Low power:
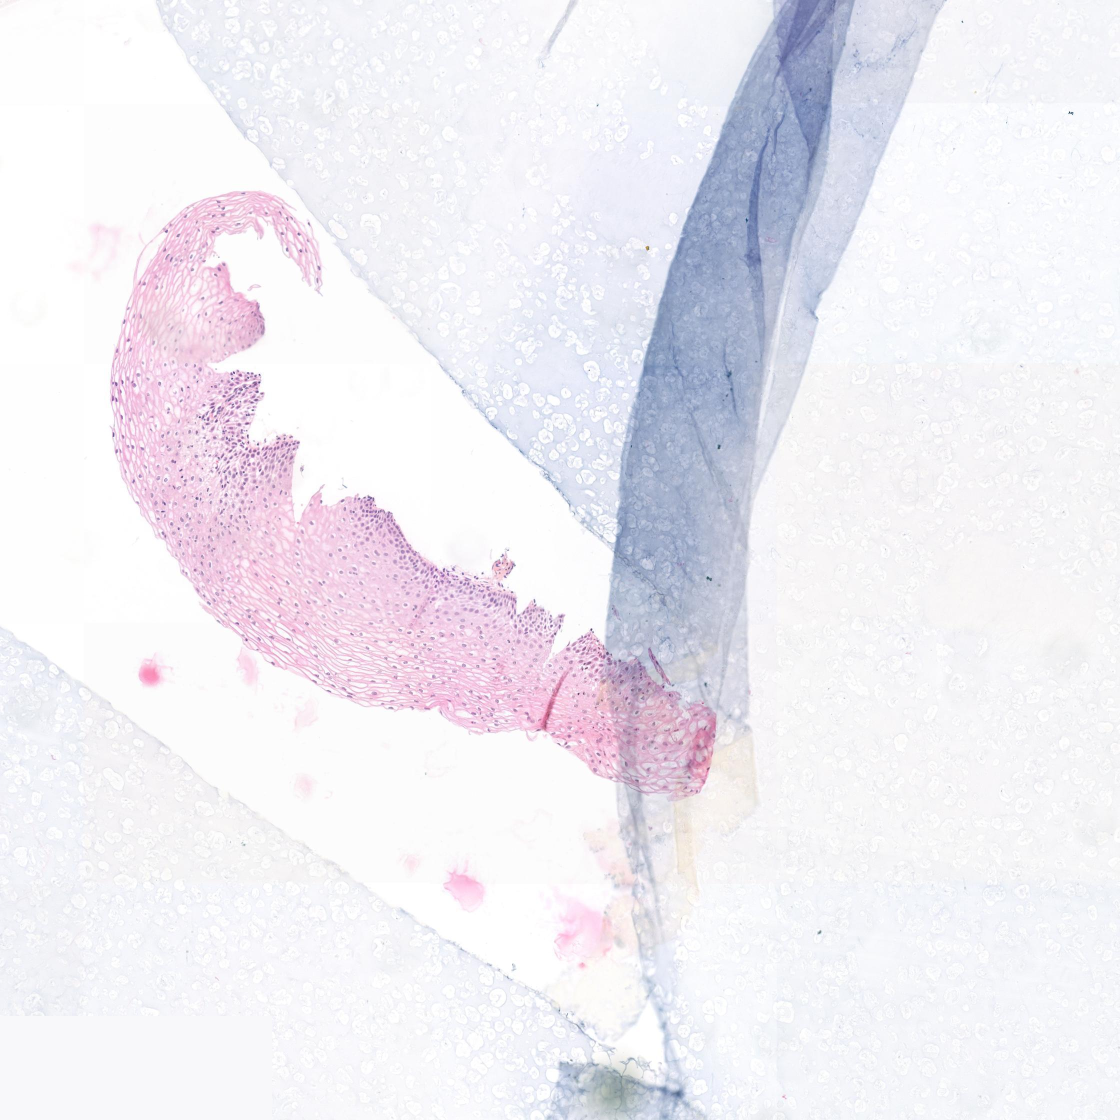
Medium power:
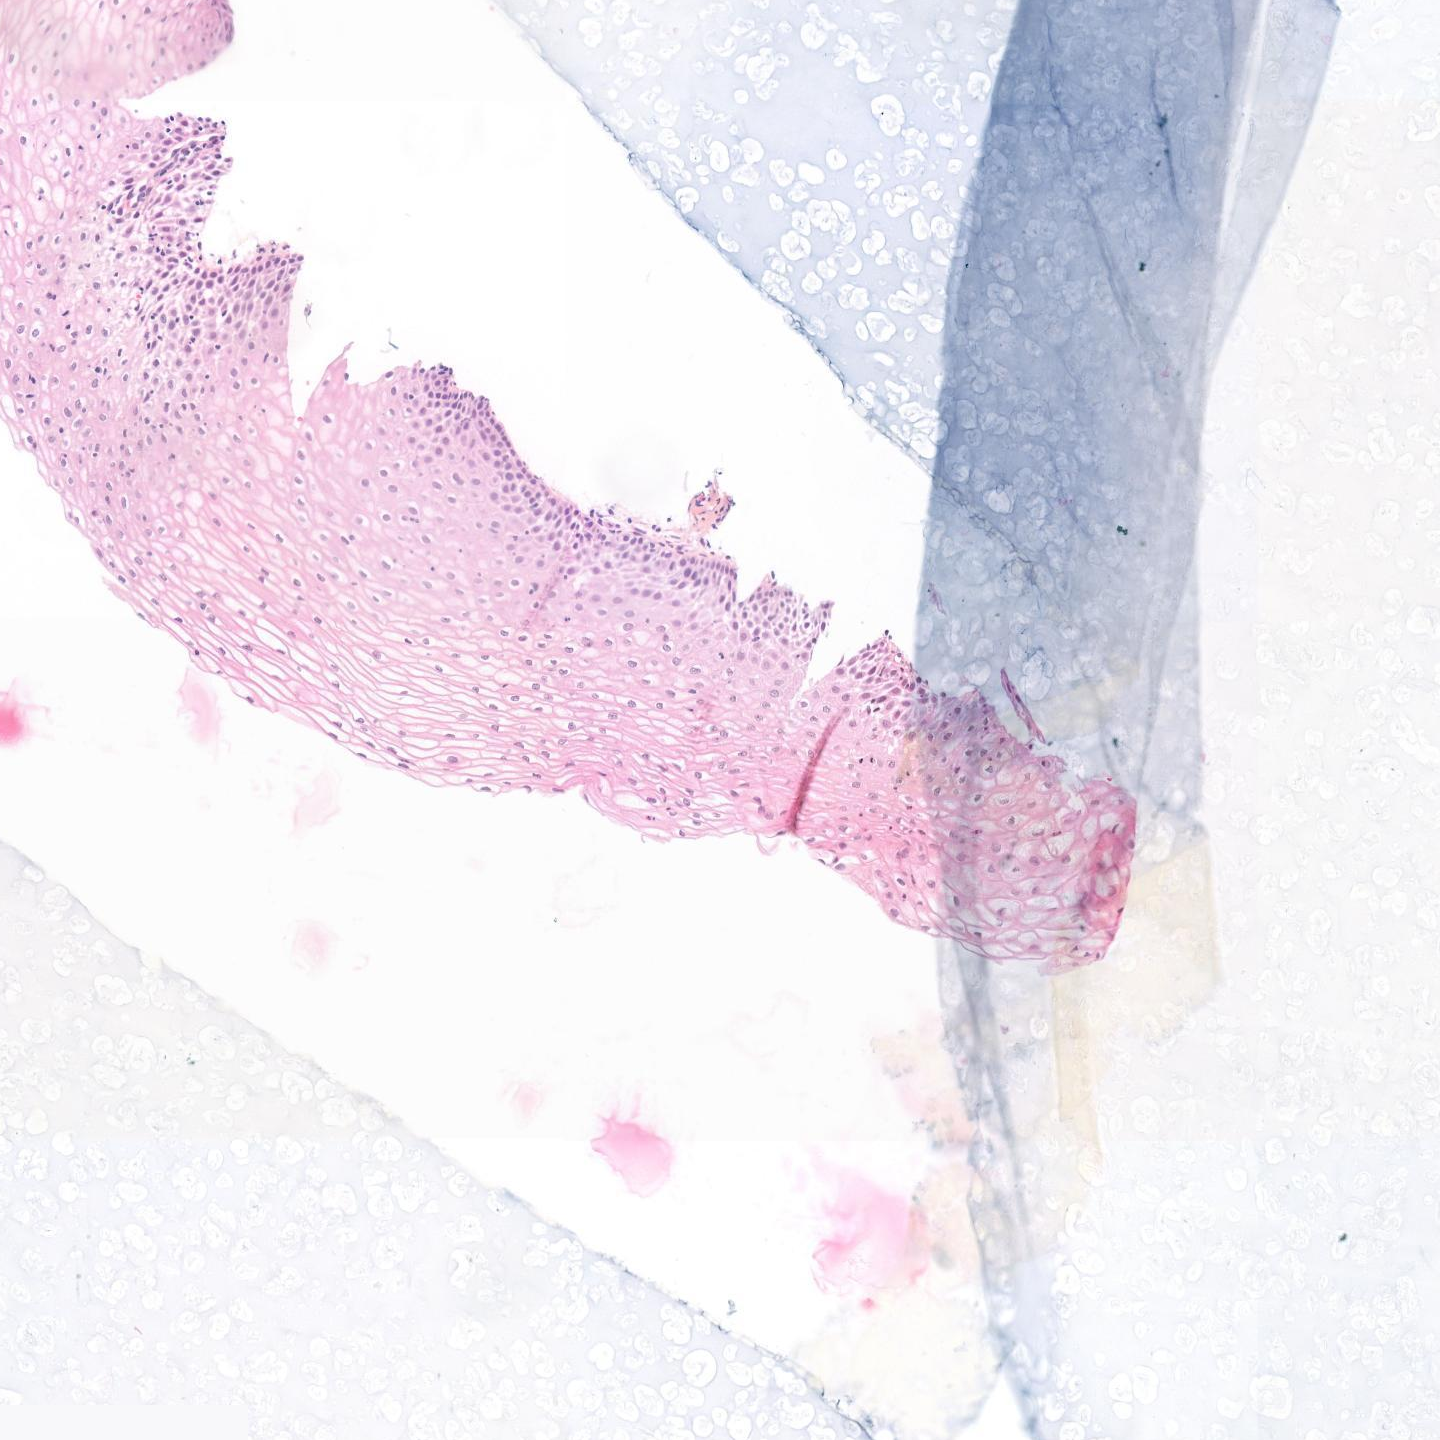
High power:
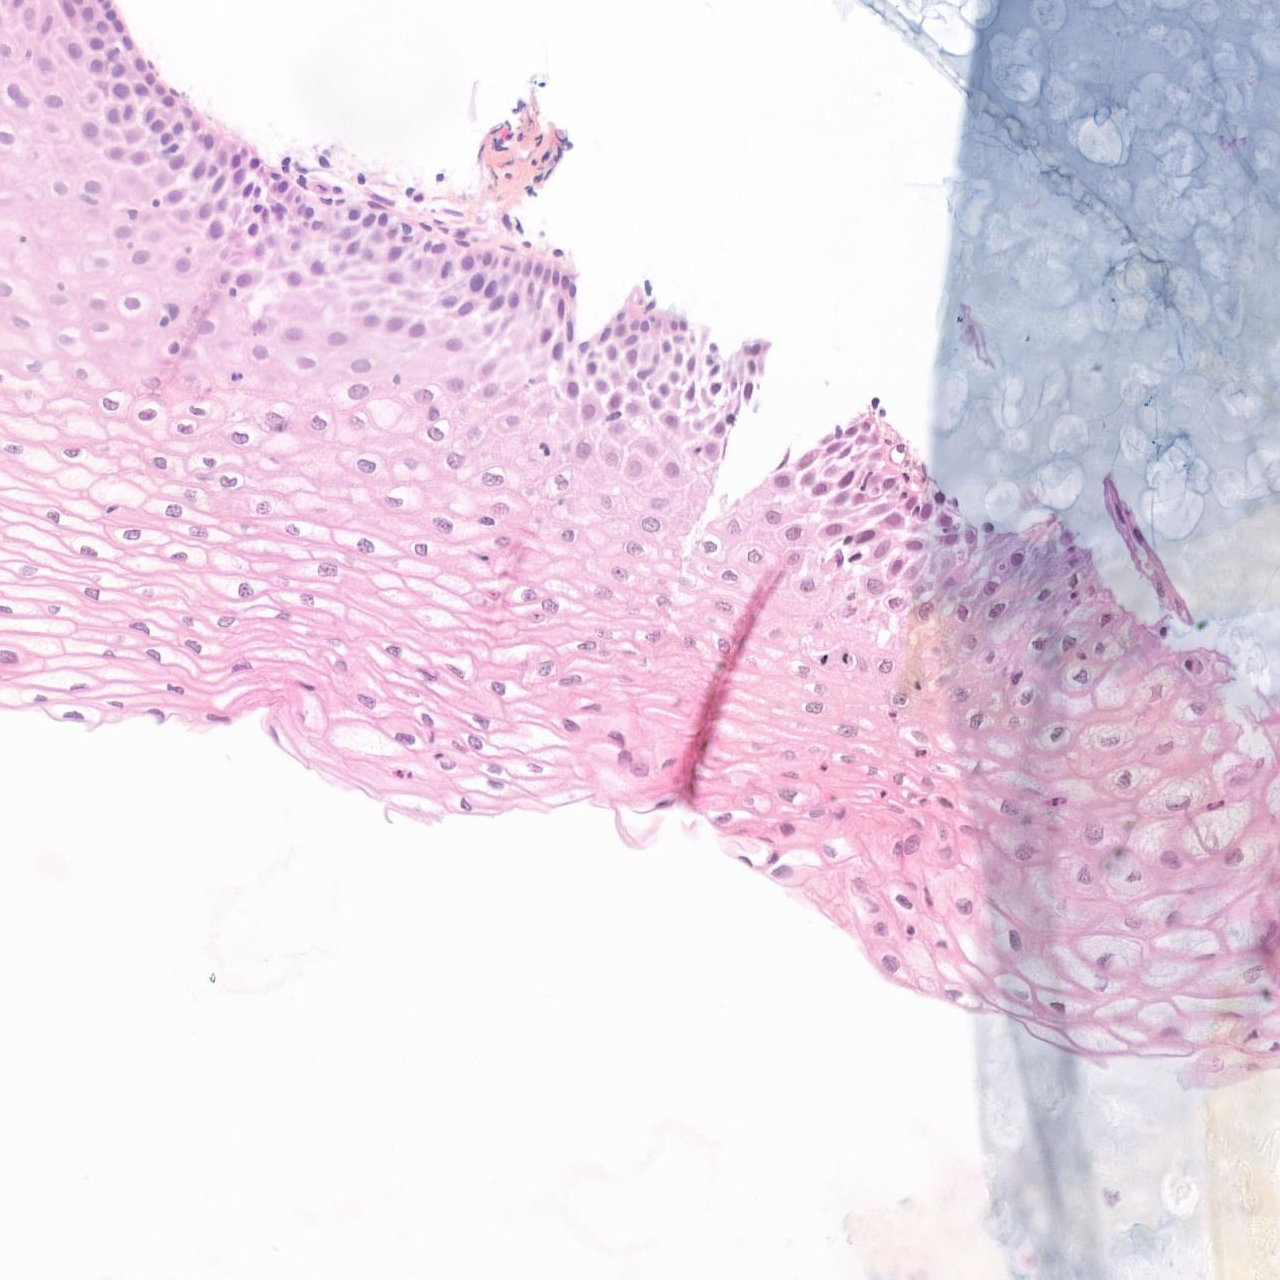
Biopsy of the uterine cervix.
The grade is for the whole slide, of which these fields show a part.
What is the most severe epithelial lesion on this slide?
Slide grade: benign.